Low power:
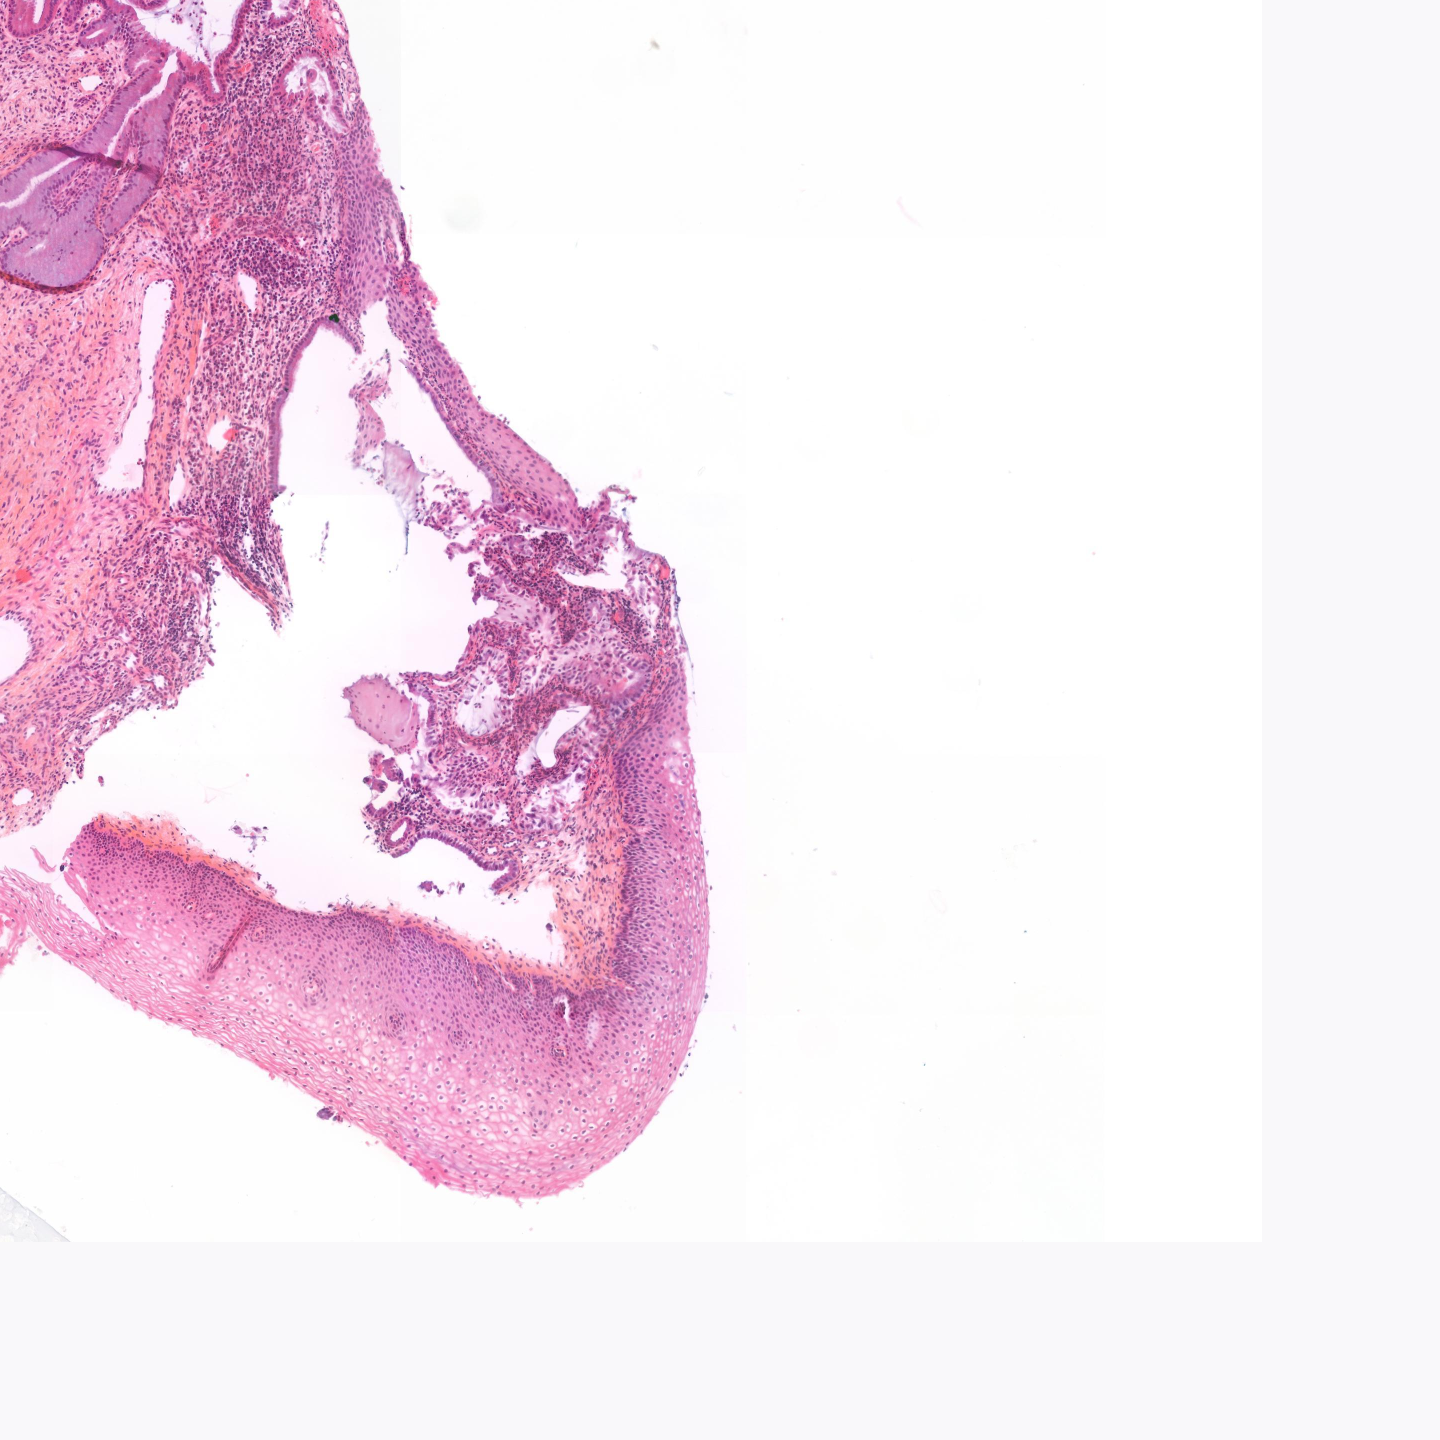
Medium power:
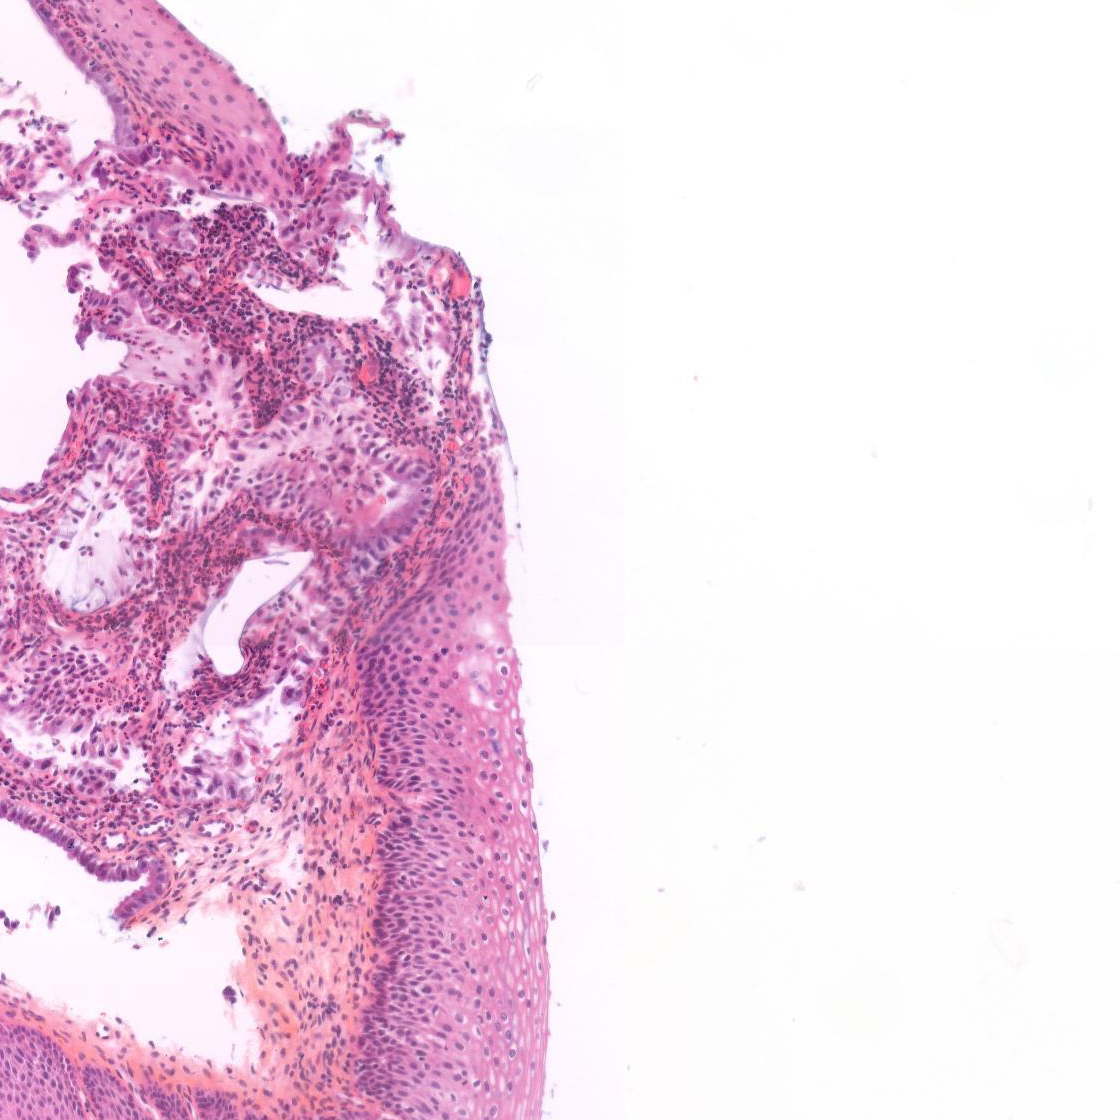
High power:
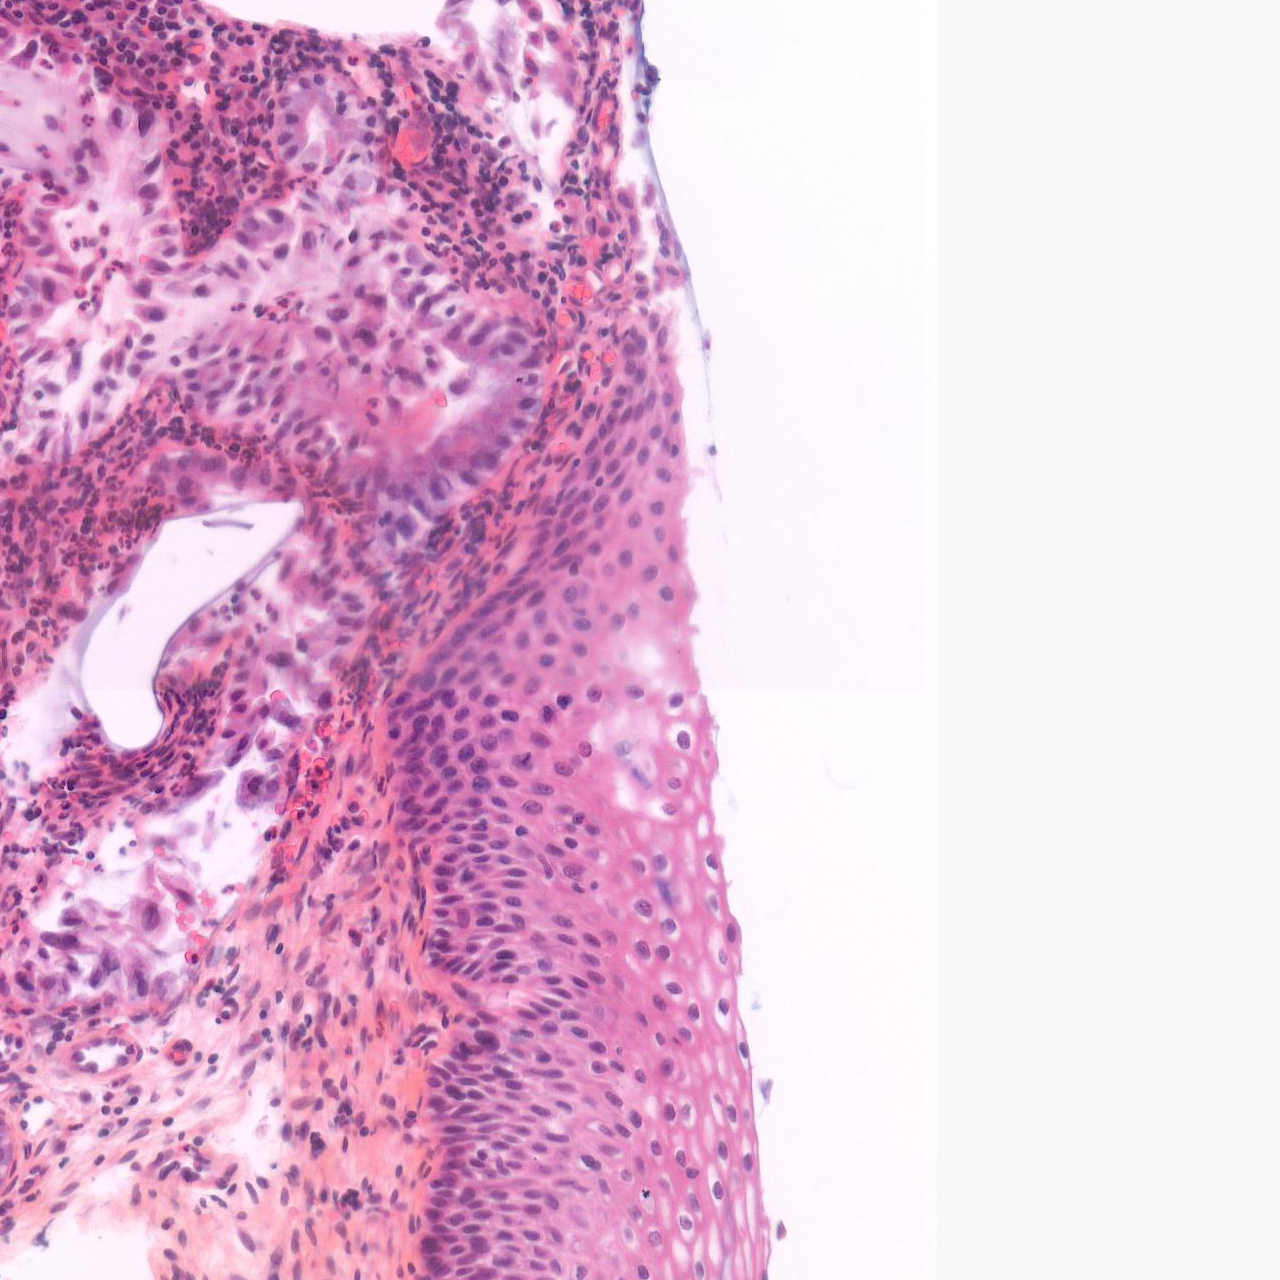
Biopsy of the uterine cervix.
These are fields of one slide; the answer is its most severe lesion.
Slide grade: low-grade squamous intraepithelial lesion.